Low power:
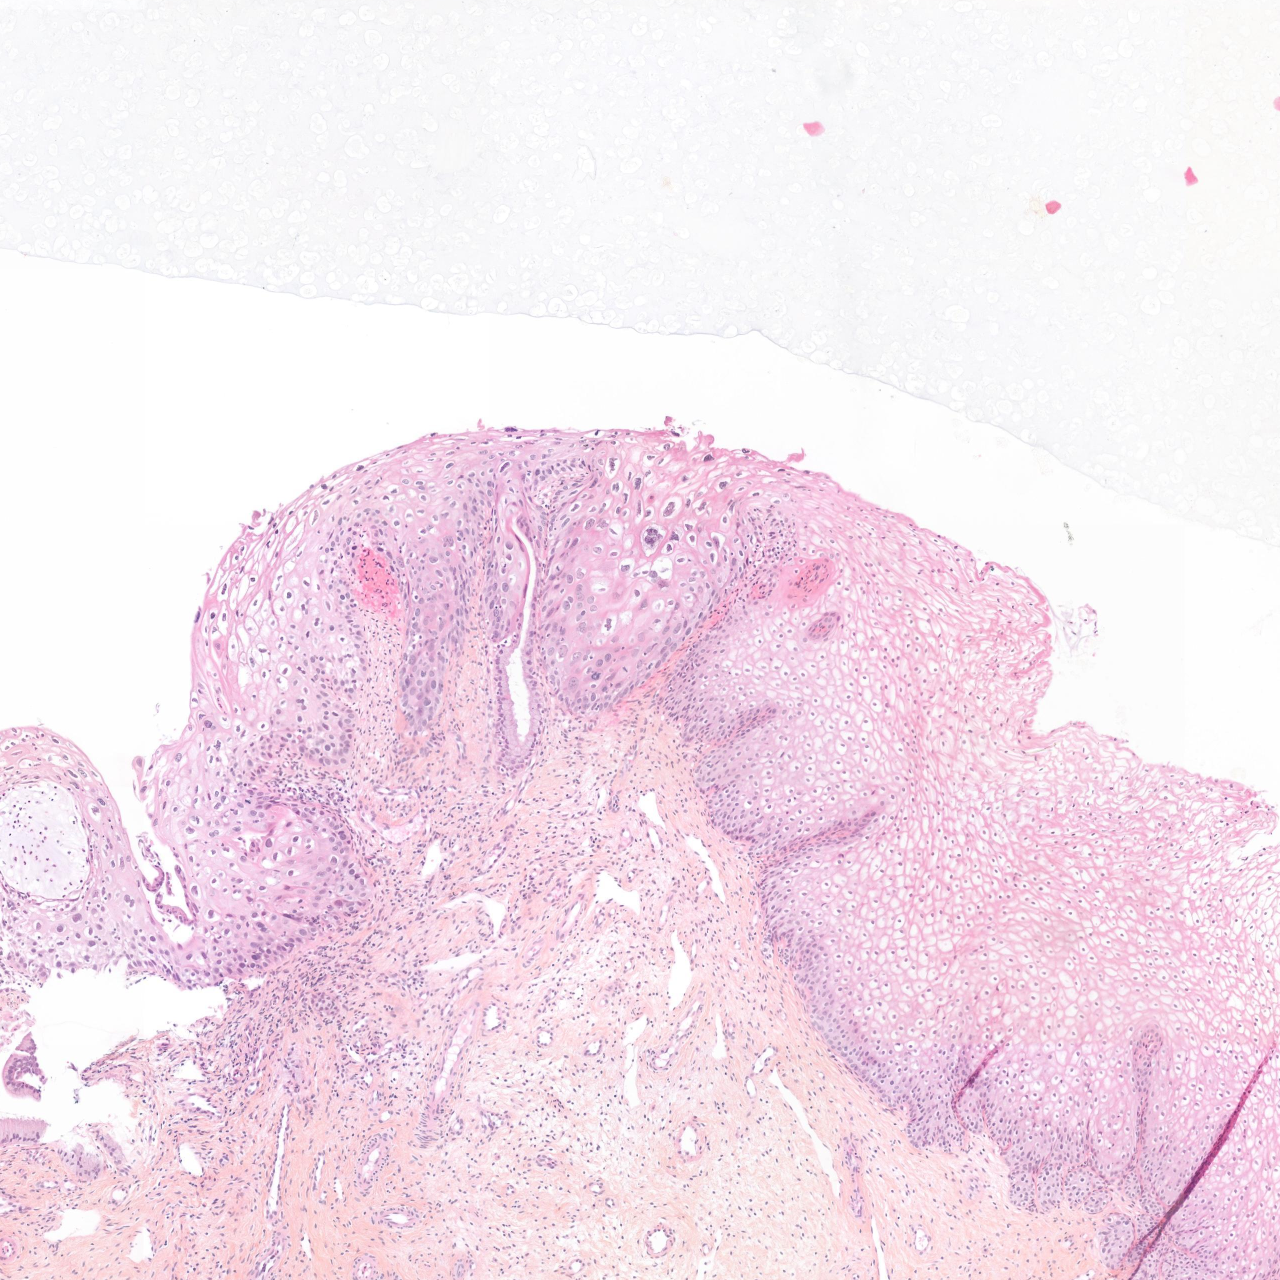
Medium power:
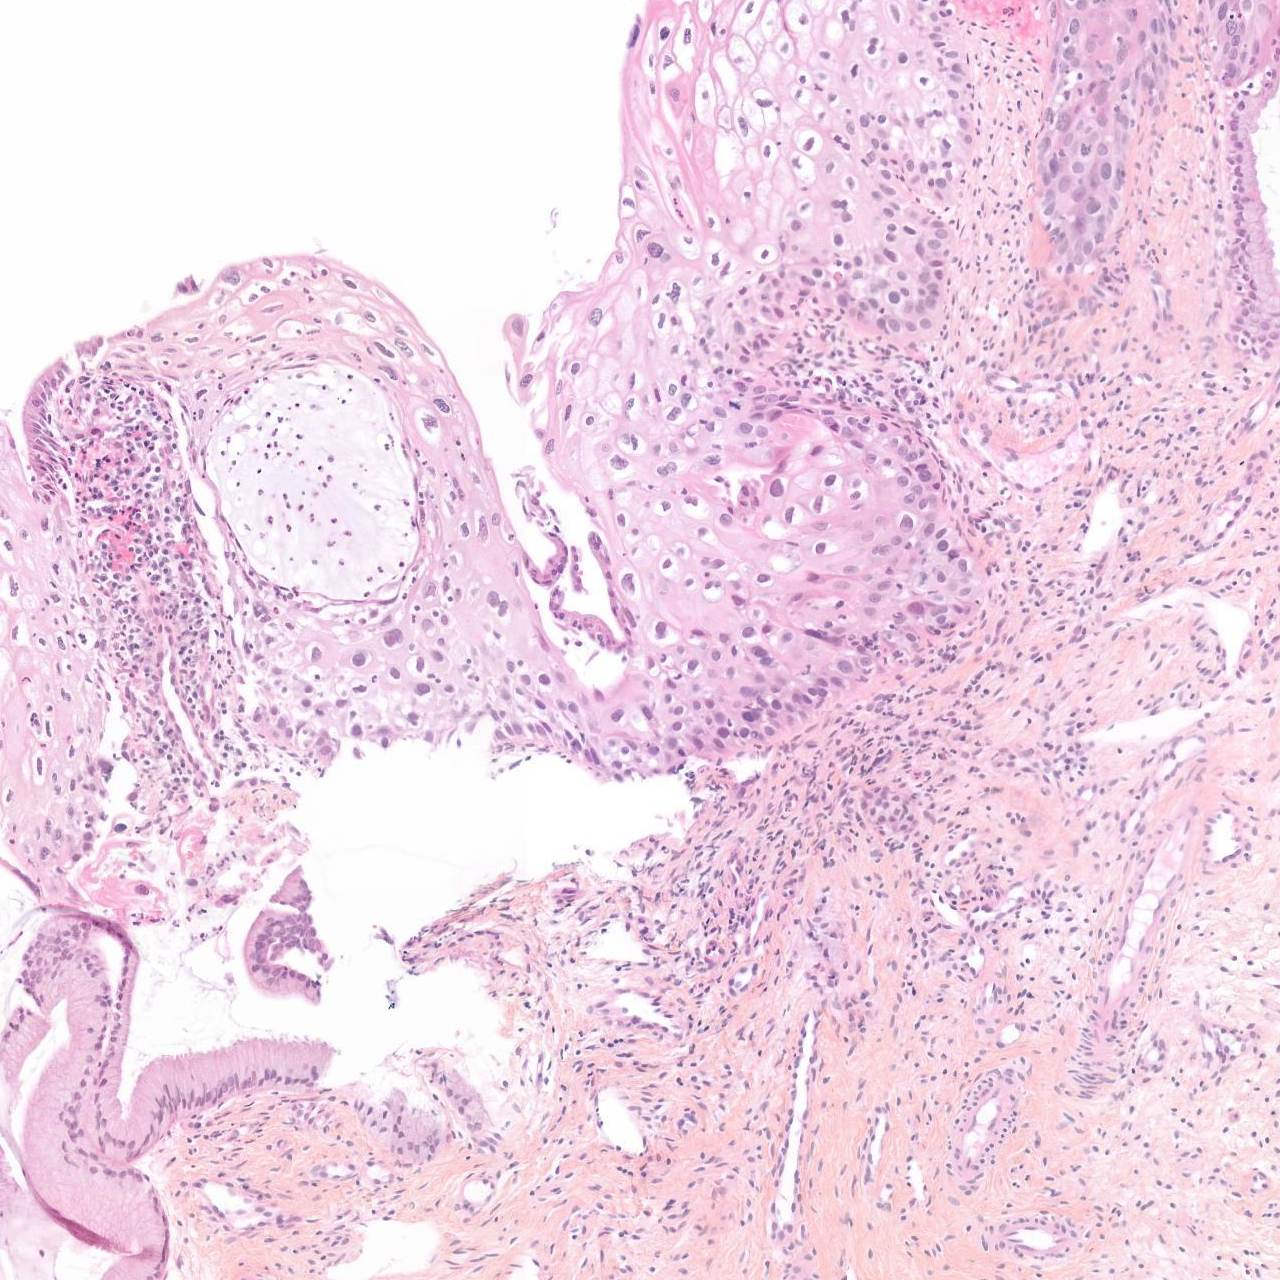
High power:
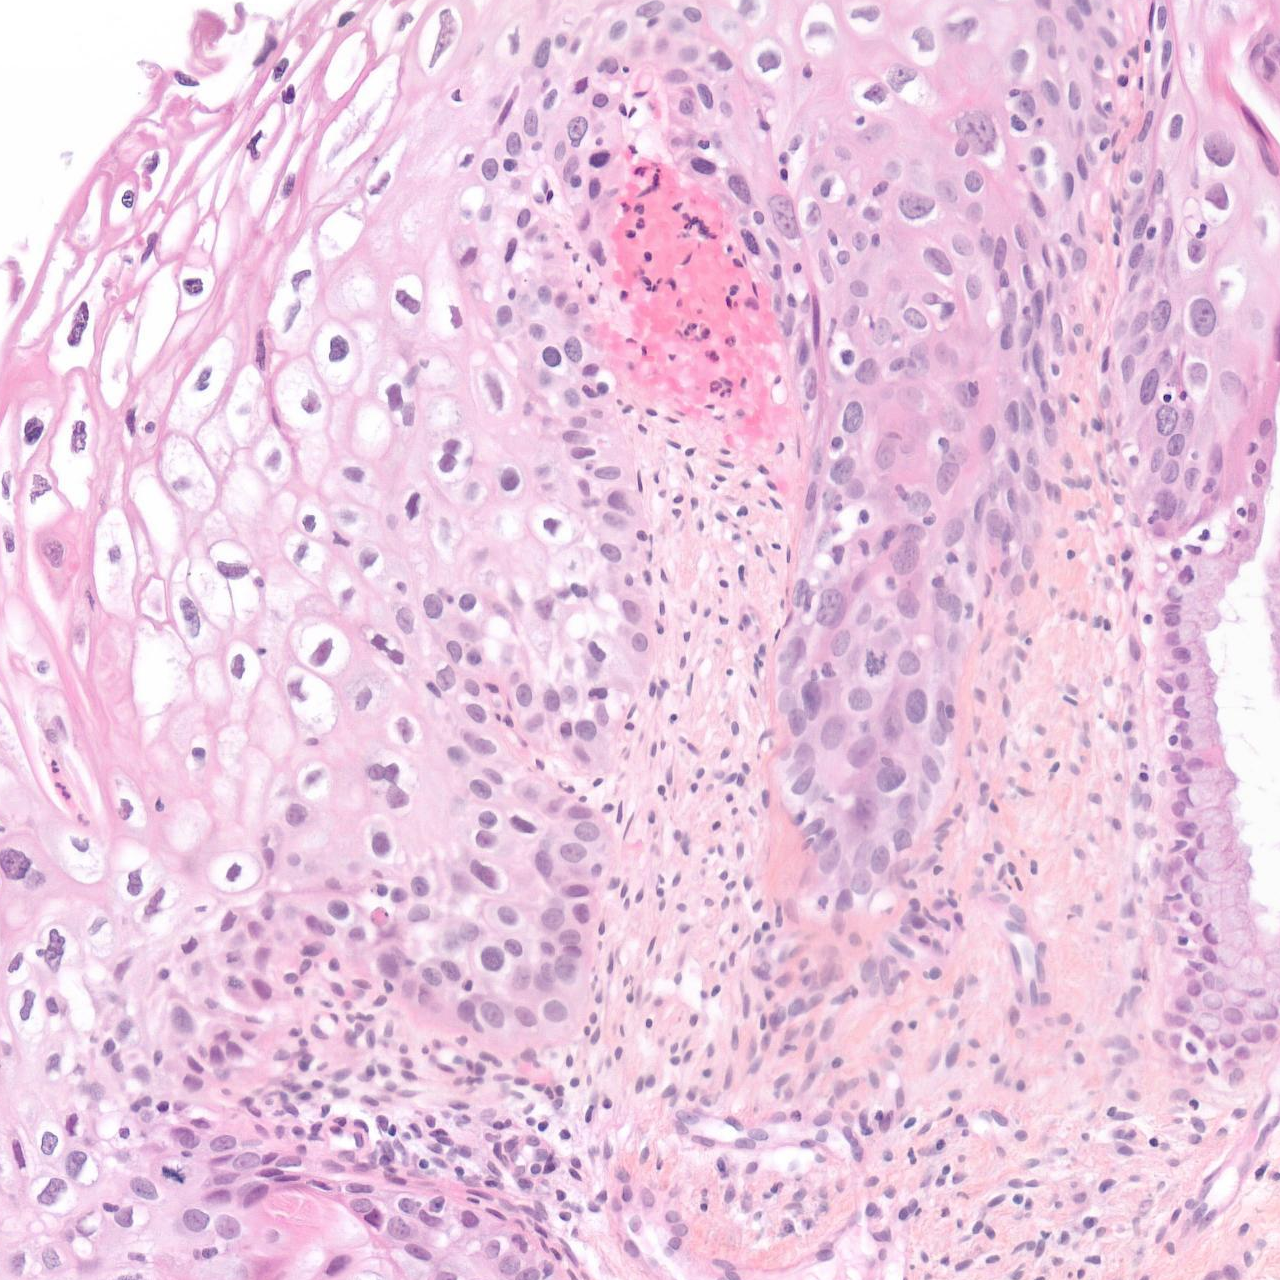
Biopsy of the uterine cervix.
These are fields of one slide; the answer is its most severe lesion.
Most severe finding on the slide: low-grade squamous intraepithelial lesion.